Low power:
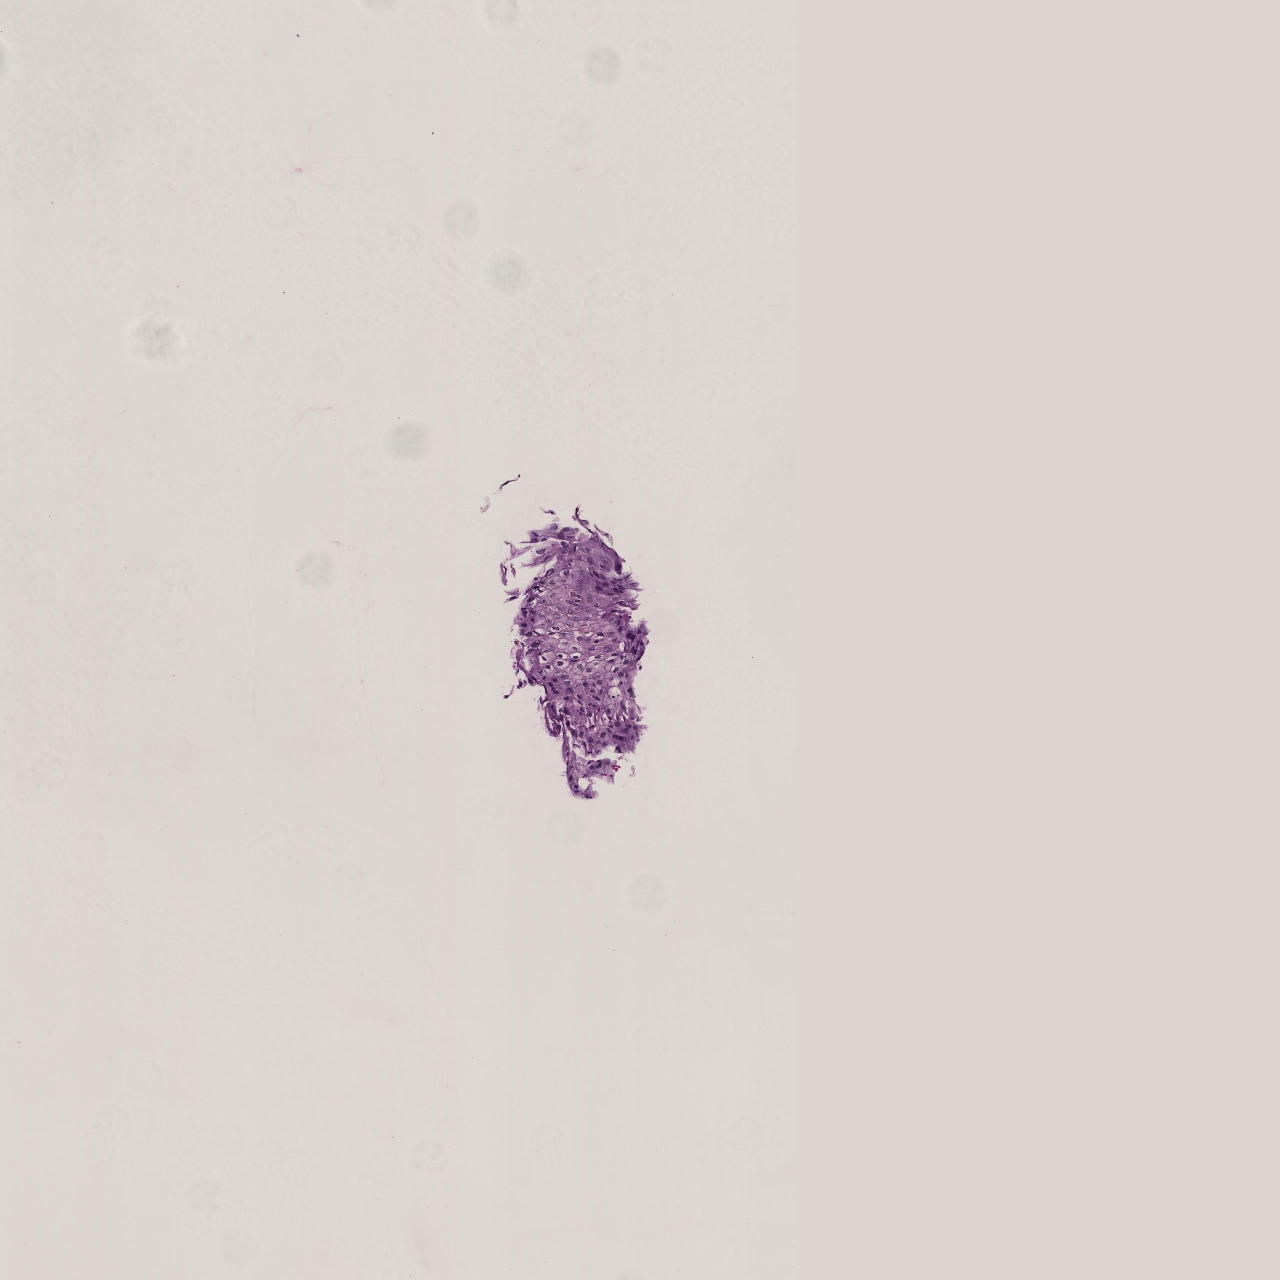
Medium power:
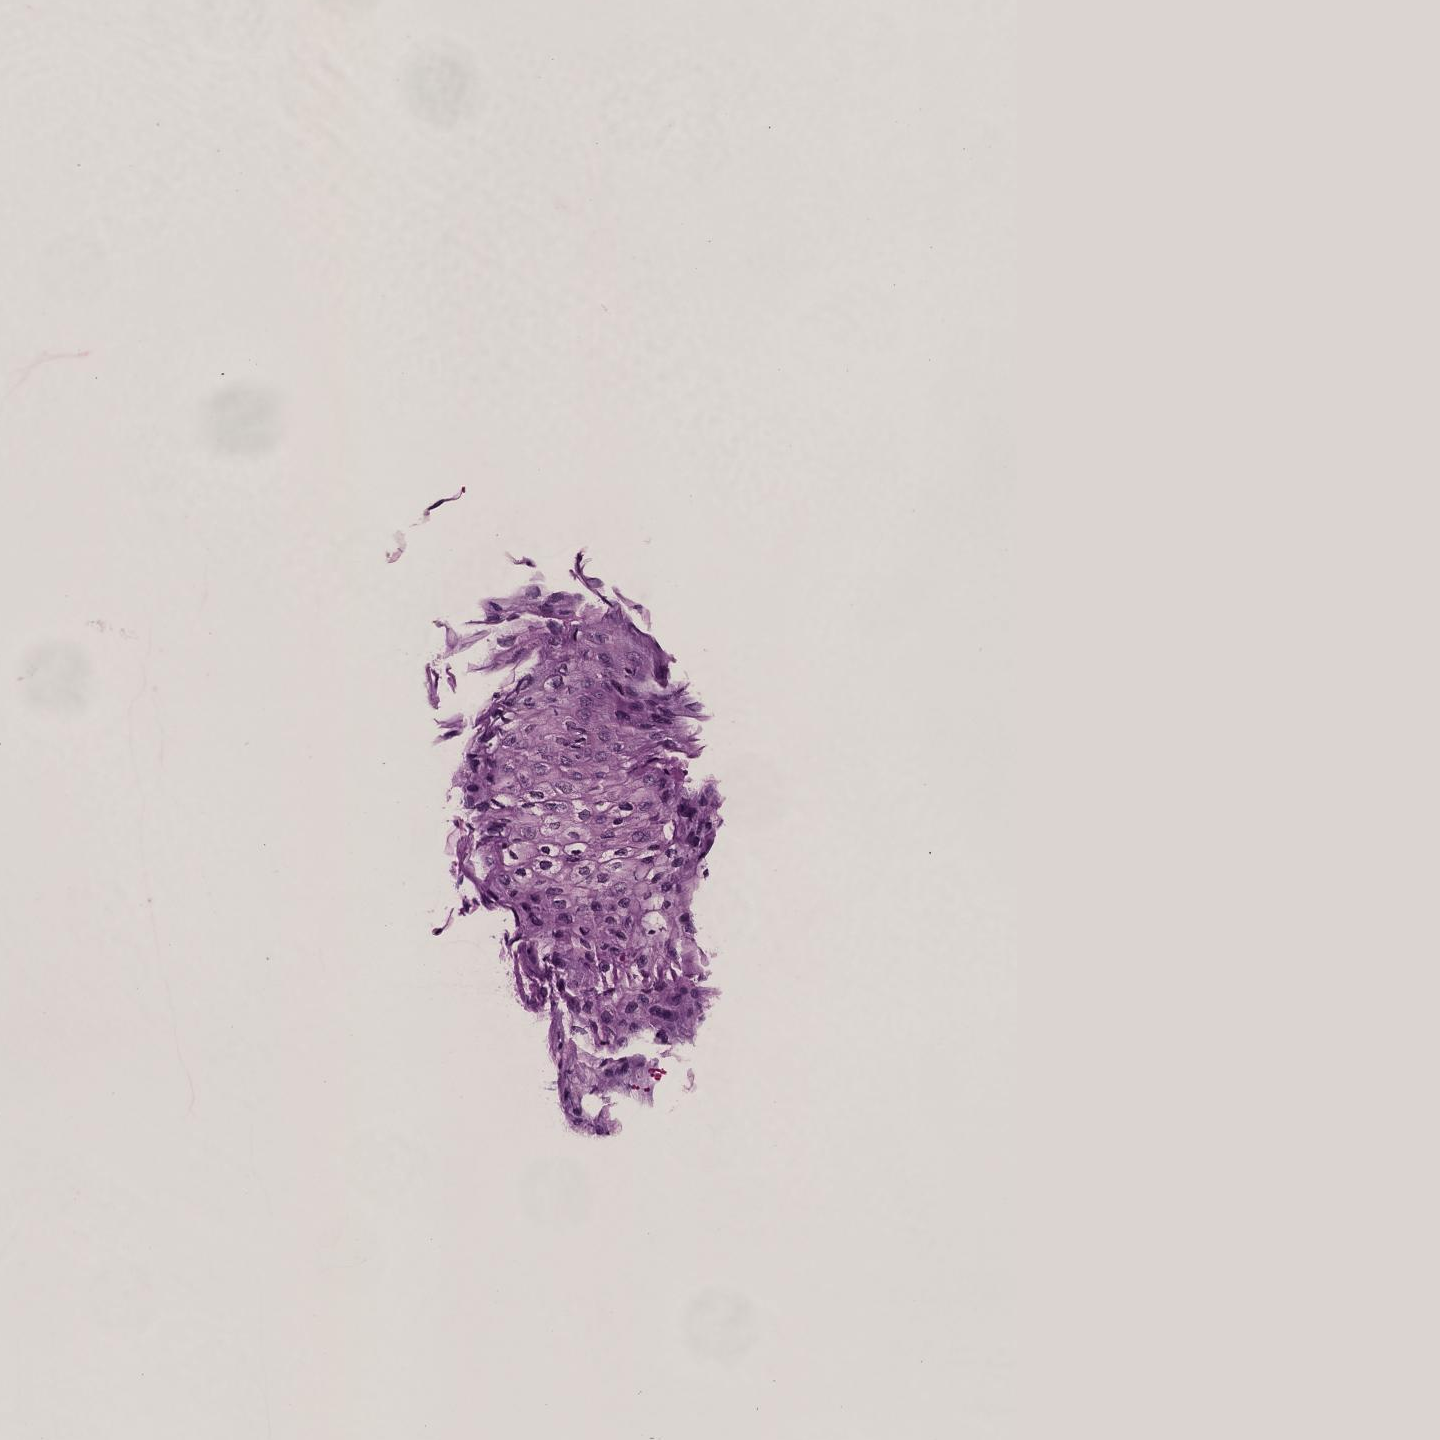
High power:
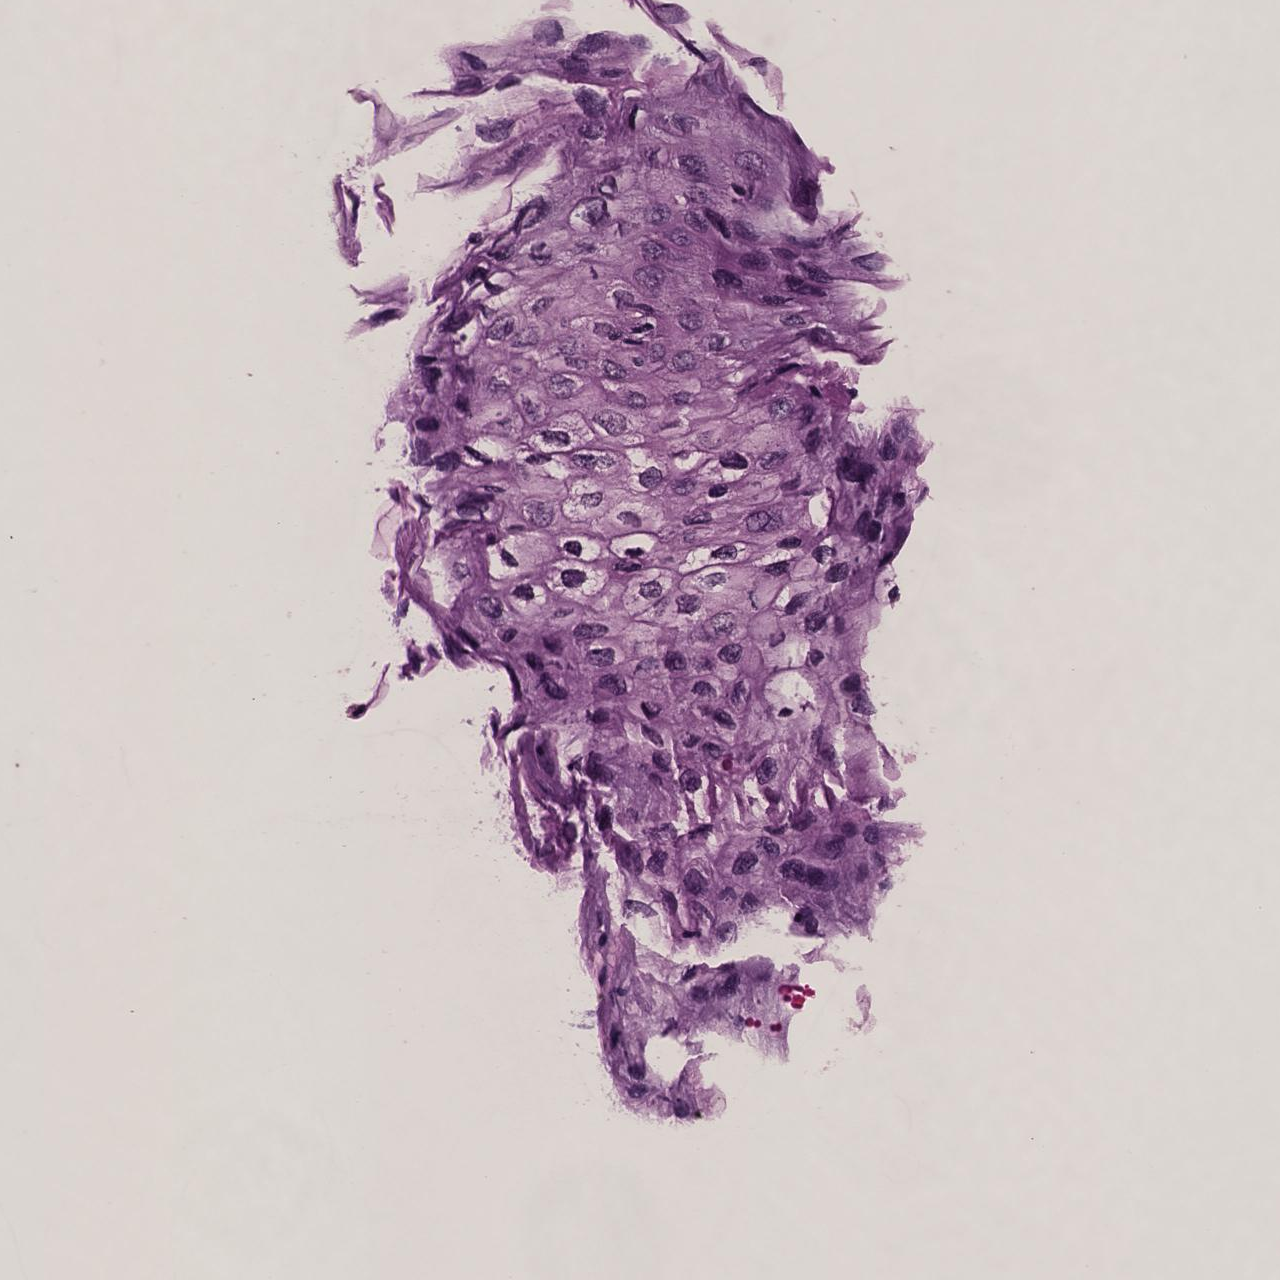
Biopsy of the uterine cervix.
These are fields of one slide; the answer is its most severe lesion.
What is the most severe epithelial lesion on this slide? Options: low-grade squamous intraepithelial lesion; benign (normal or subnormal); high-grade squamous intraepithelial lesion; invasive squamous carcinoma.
Low-grade squamous intraepithelial lesion.